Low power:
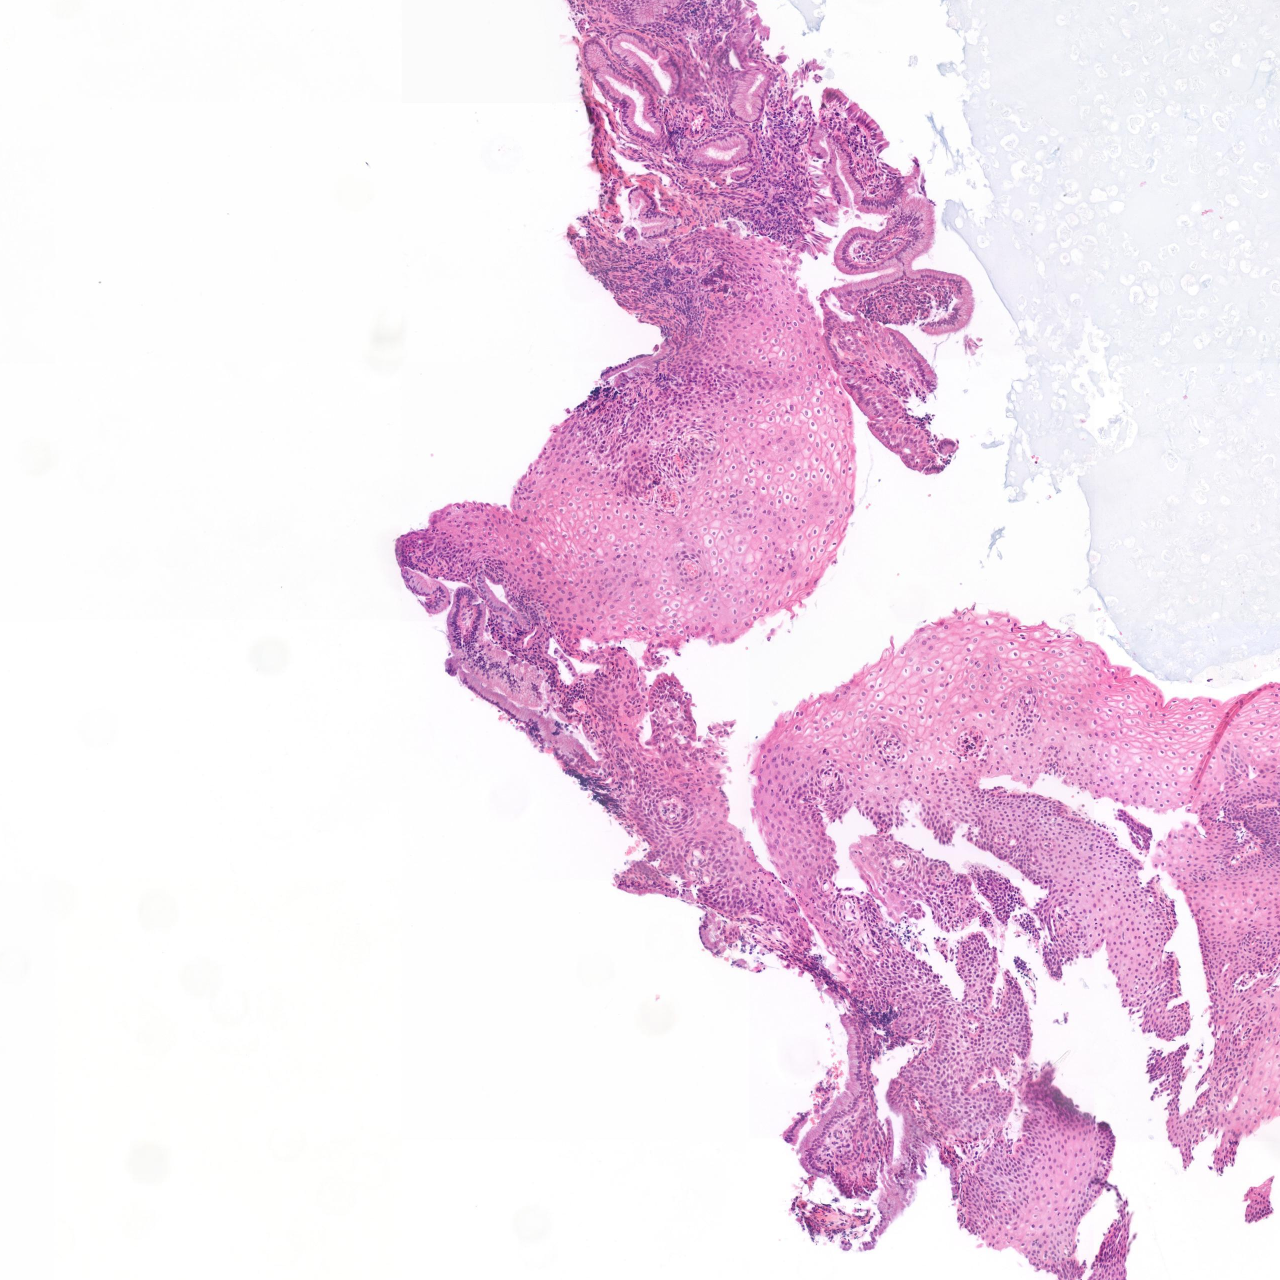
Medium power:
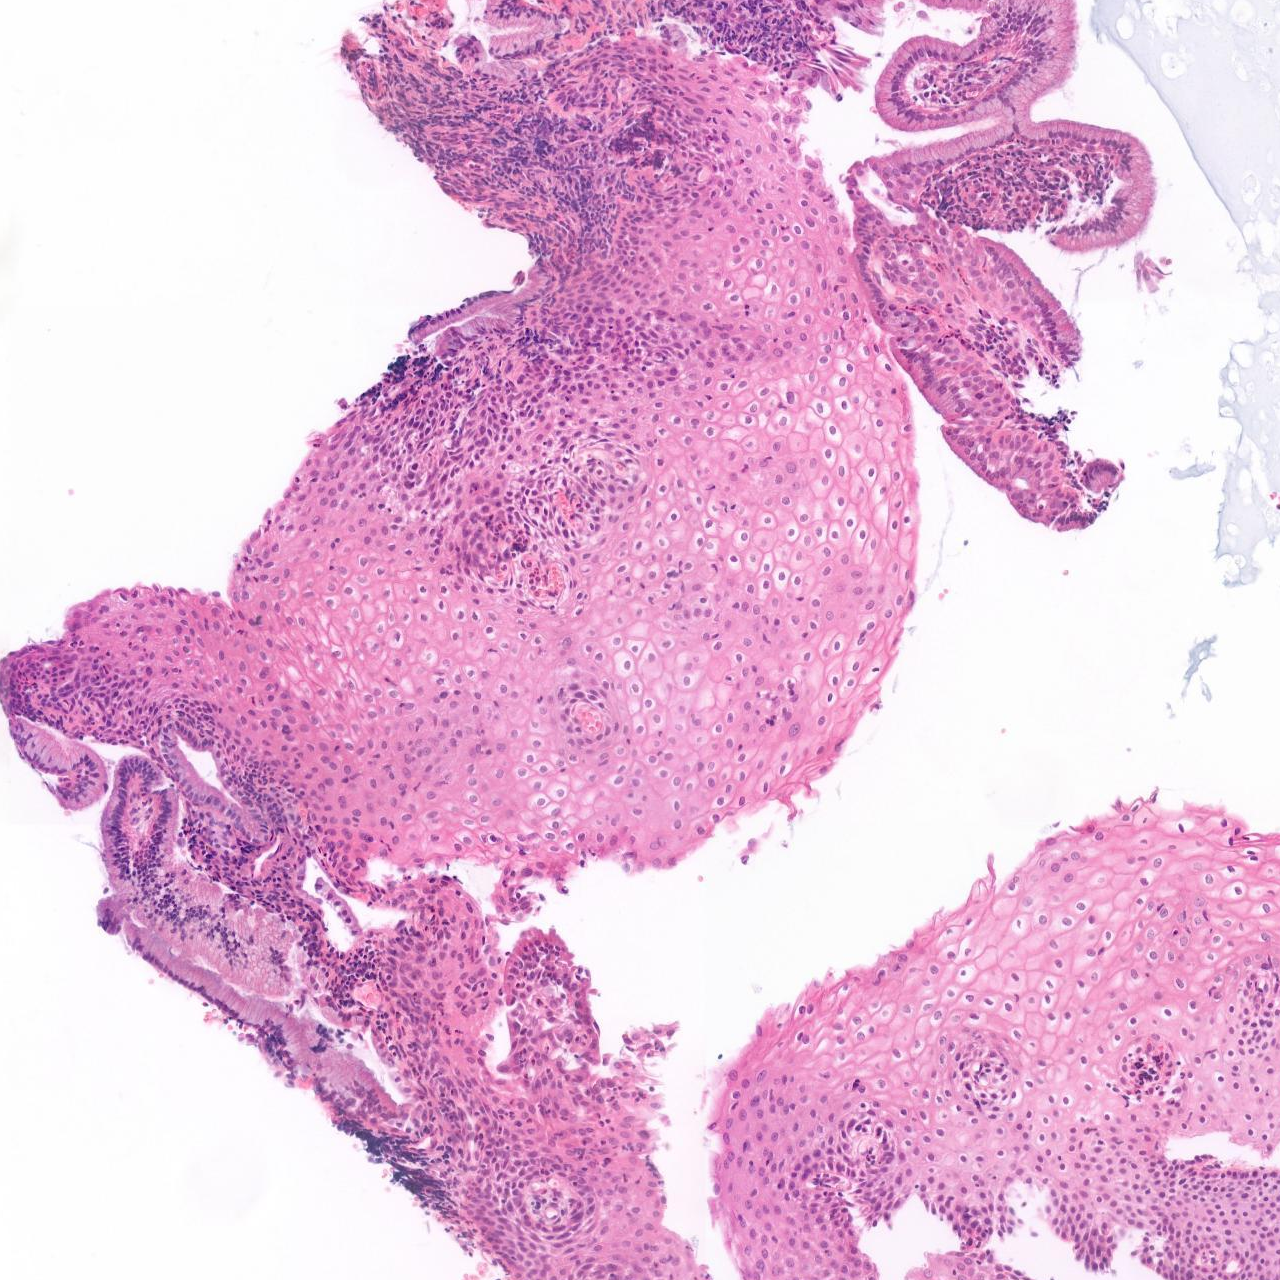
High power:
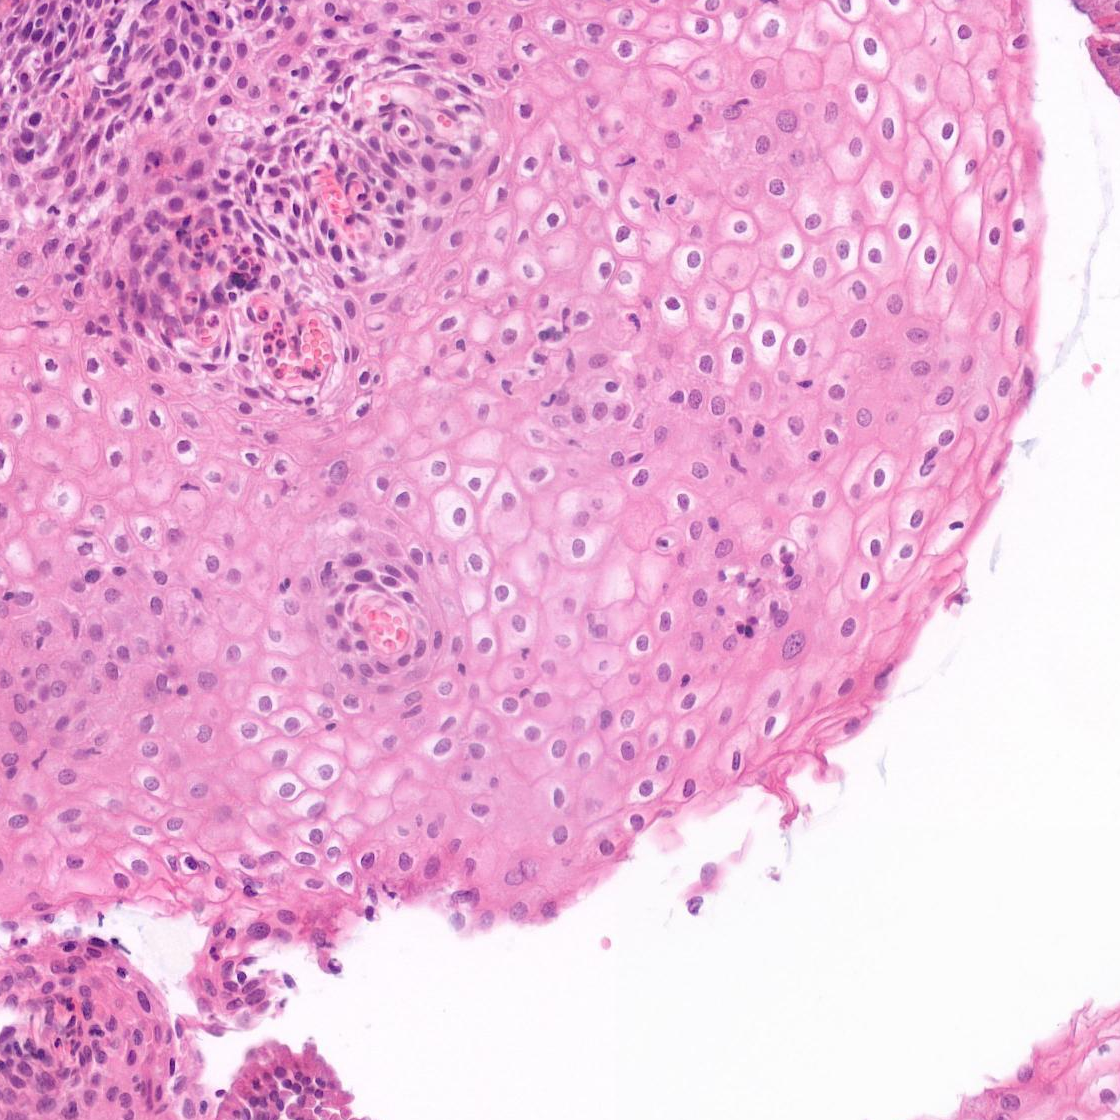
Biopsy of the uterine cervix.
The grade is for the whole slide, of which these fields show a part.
Slide grade: LSIL (low-grade squamous intraepithelial lesion).